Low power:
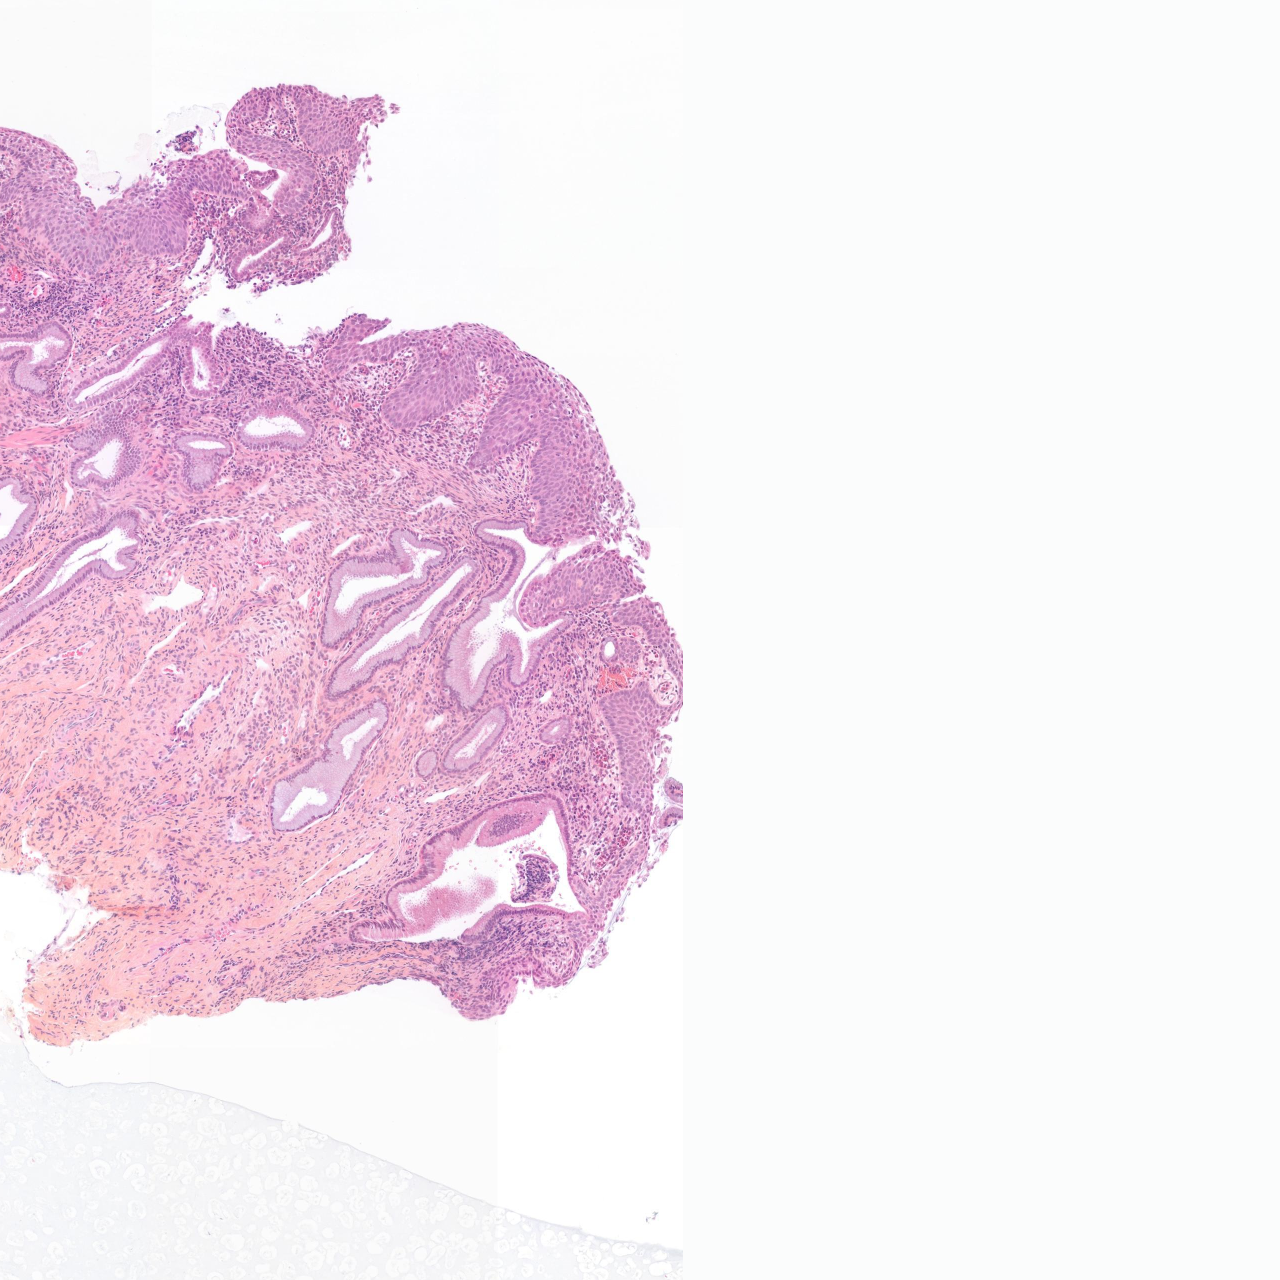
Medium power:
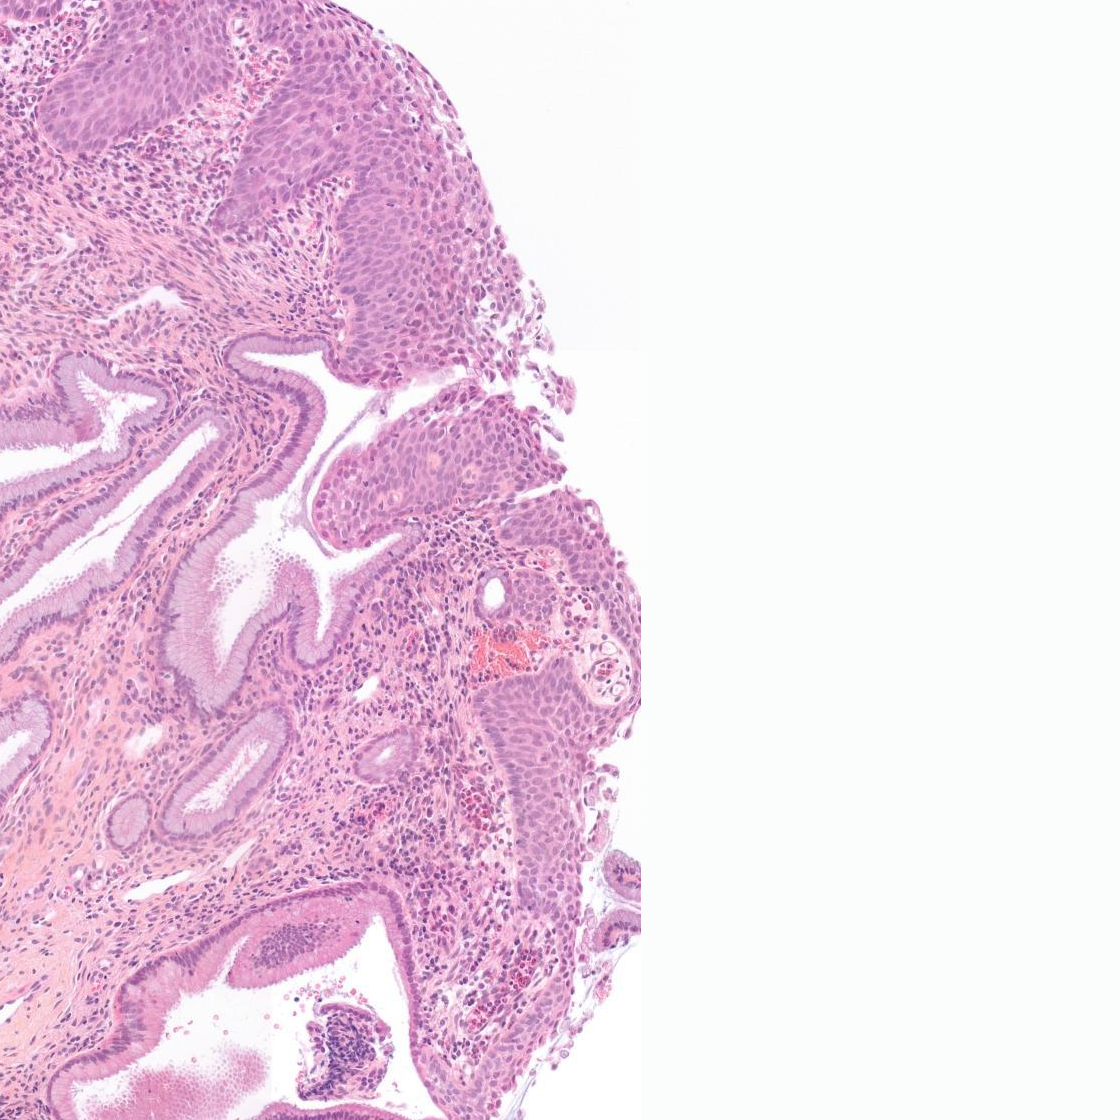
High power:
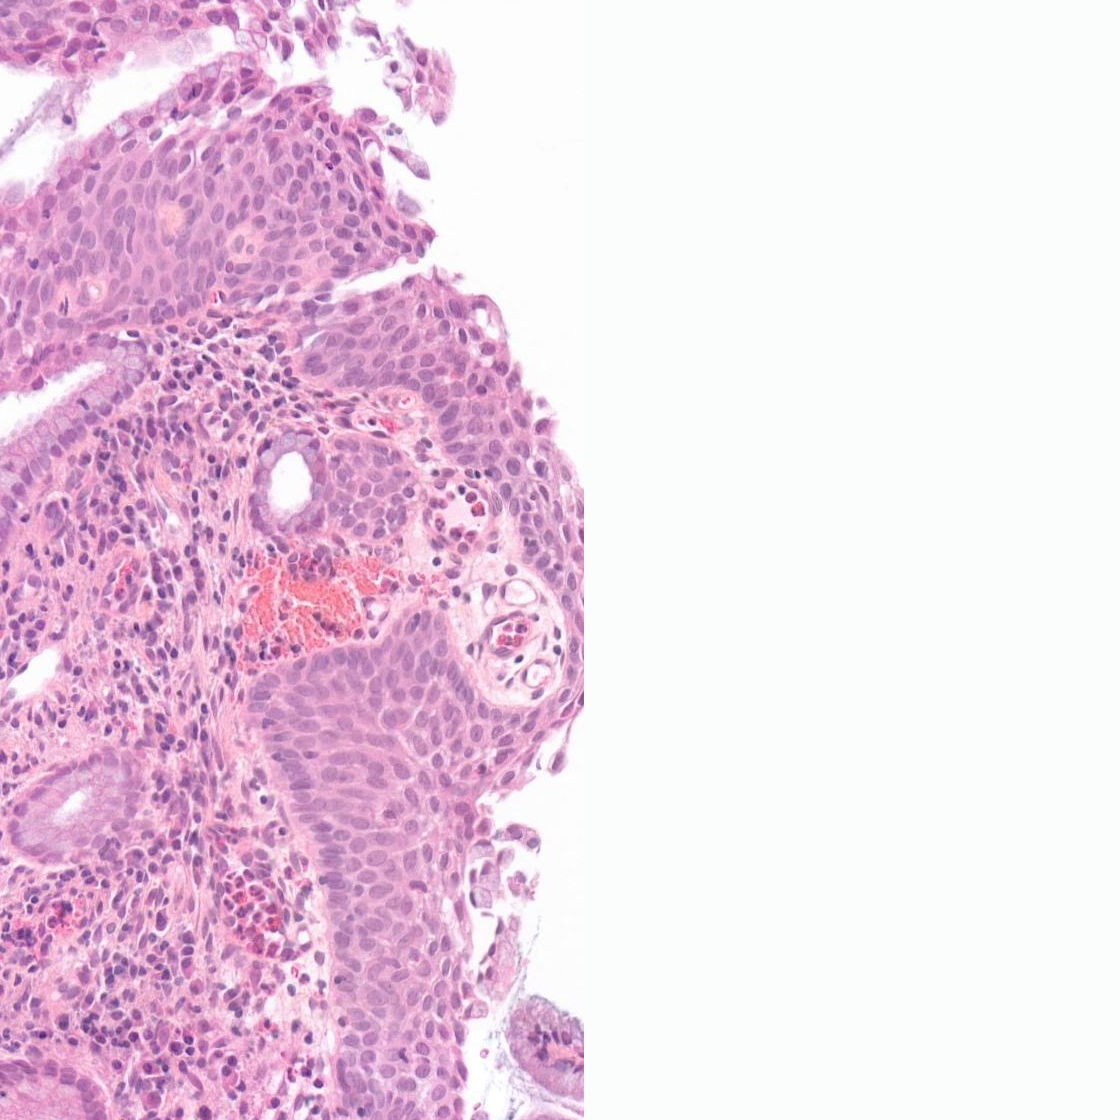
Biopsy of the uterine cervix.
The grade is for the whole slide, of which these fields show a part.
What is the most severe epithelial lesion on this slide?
Slide grade: LSIL (low-grade squamous intraepithelial lesion).